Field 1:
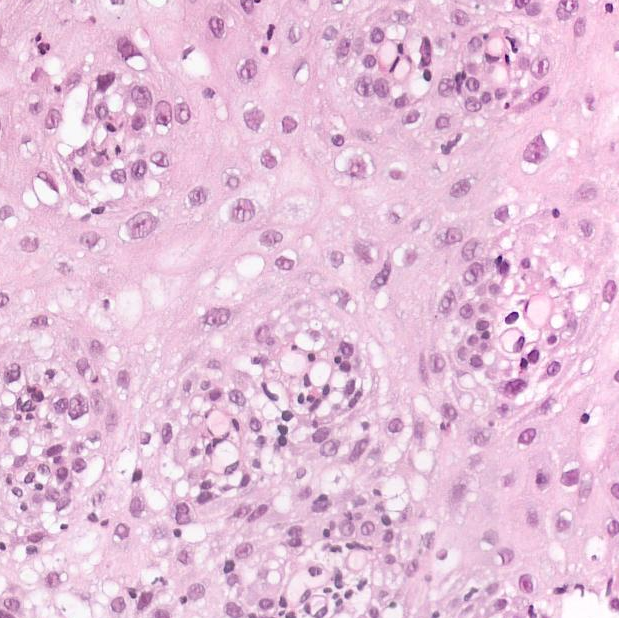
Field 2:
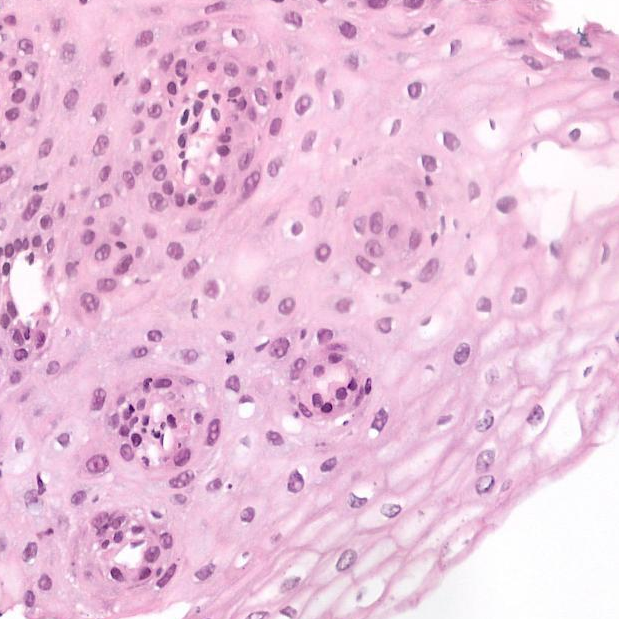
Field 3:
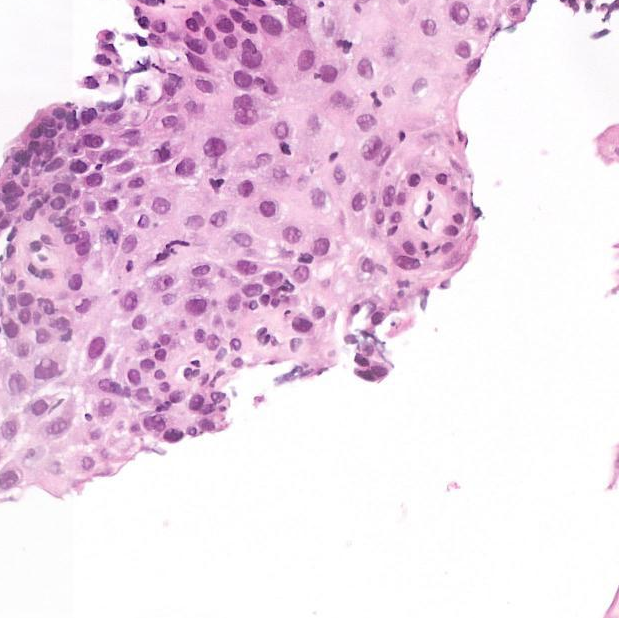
Cervical biopsy.
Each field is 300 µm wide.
Field 1: benign (normal or subnormal).
Field 2: benign (normal or subnormal).
Field 3: benign (normal or subnormal).